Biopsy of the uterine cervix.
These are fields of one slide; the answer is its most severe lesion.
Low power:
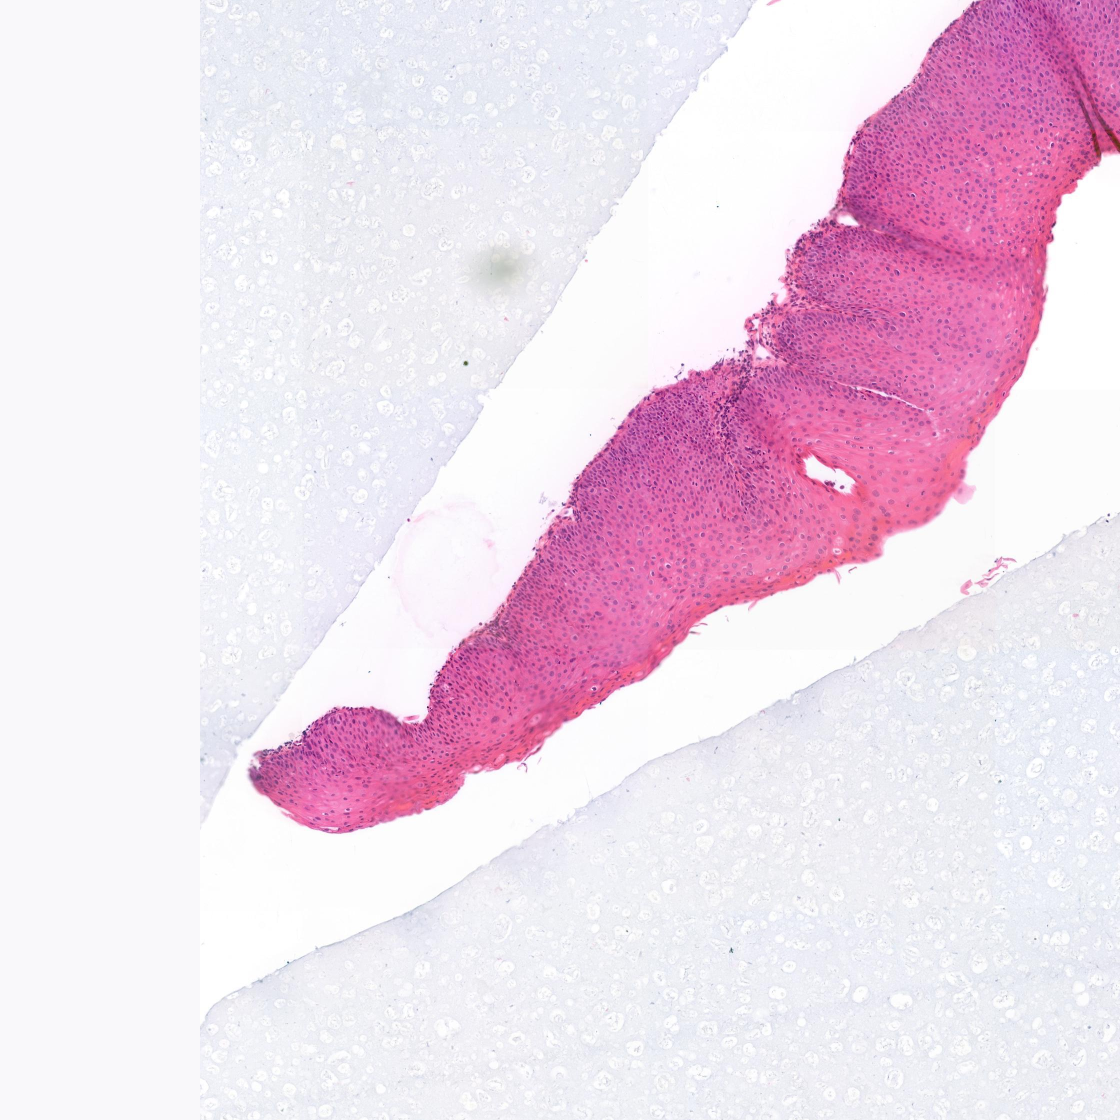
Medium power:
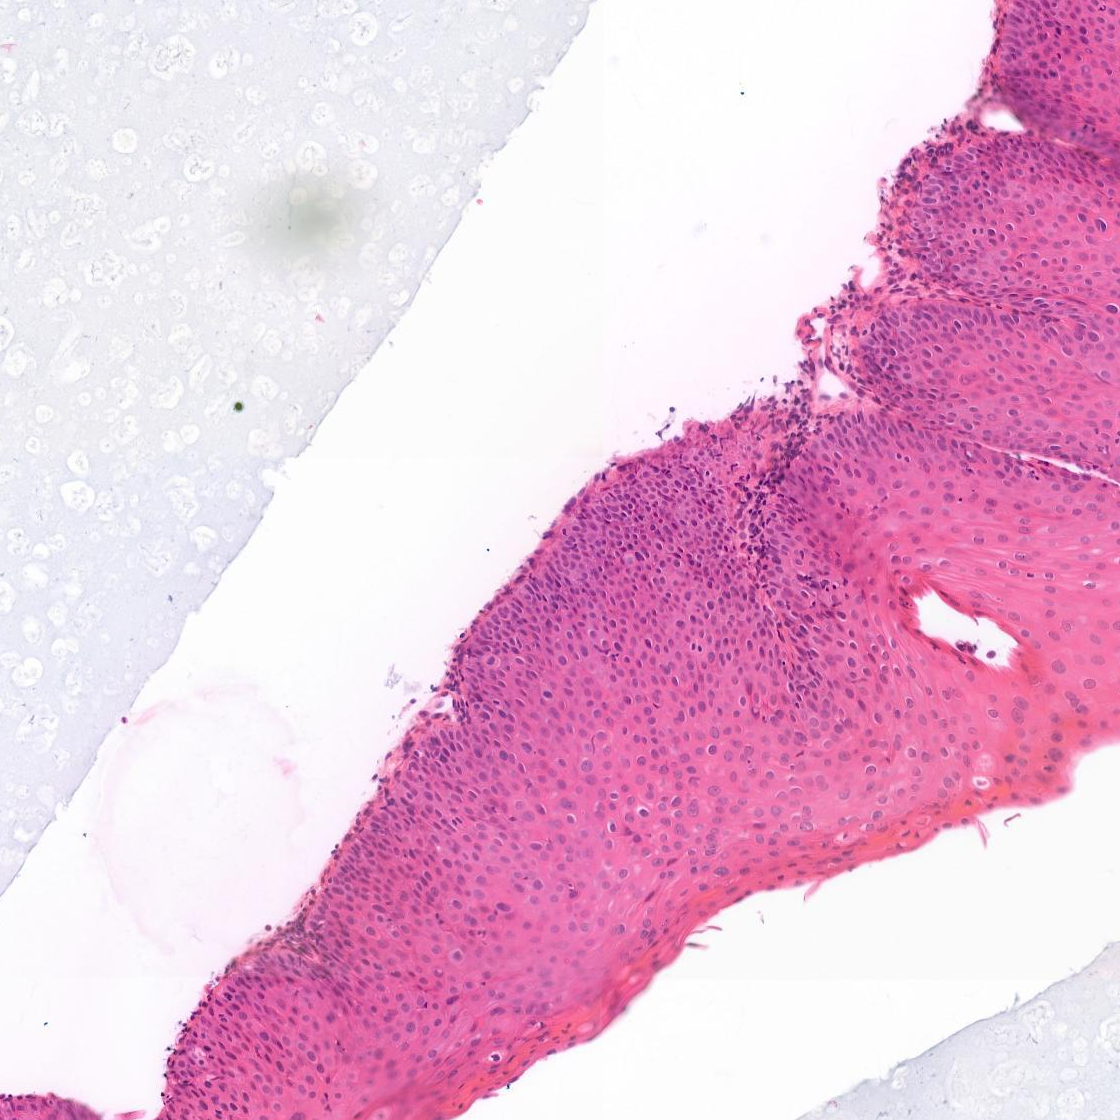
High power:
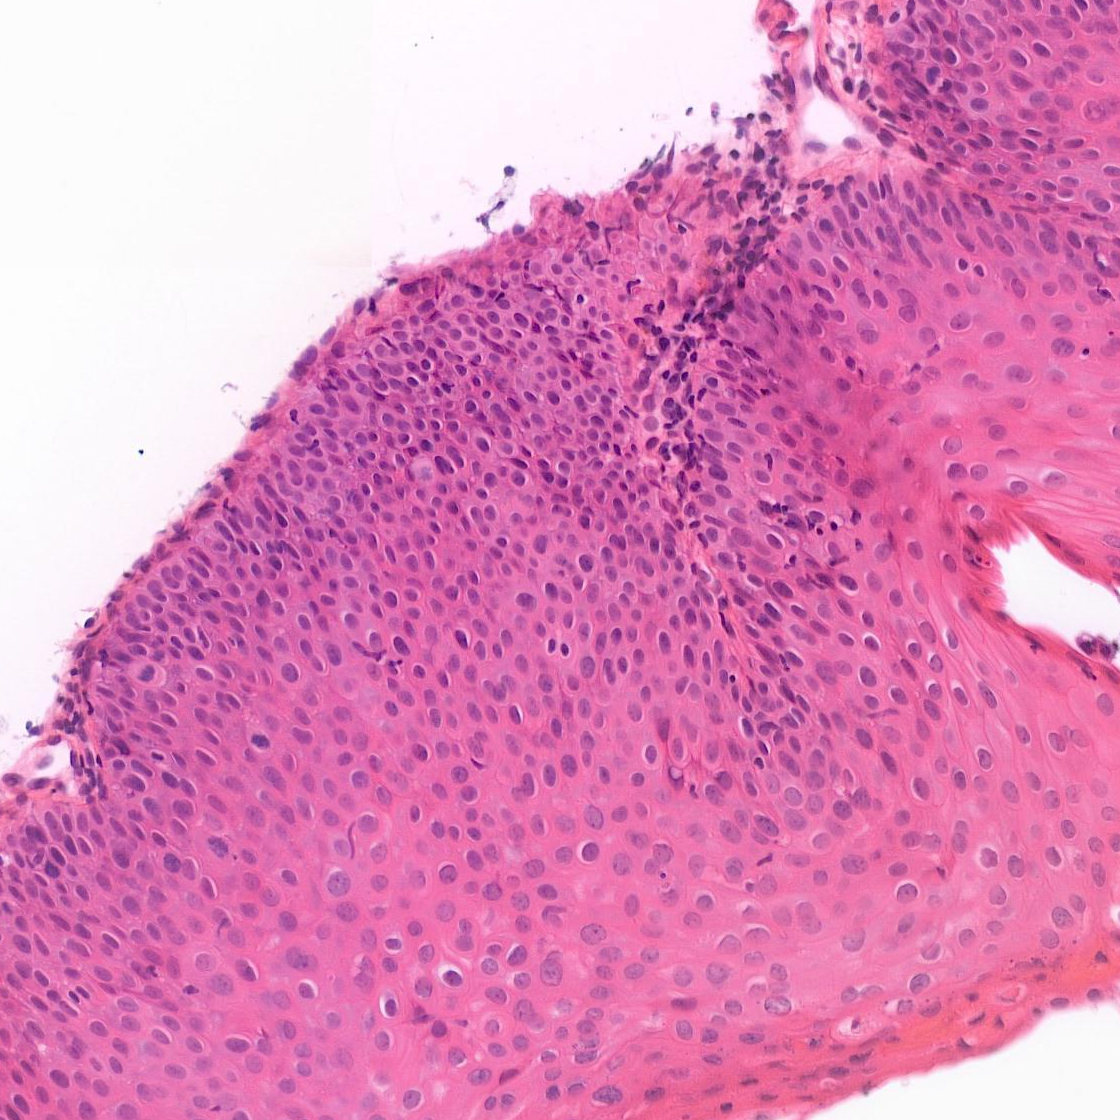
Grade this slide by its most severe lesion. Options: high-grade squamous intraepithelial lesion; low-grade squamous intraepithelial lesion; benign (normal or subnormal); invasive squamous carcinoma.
High-grade squamous intraepithelial lesion.